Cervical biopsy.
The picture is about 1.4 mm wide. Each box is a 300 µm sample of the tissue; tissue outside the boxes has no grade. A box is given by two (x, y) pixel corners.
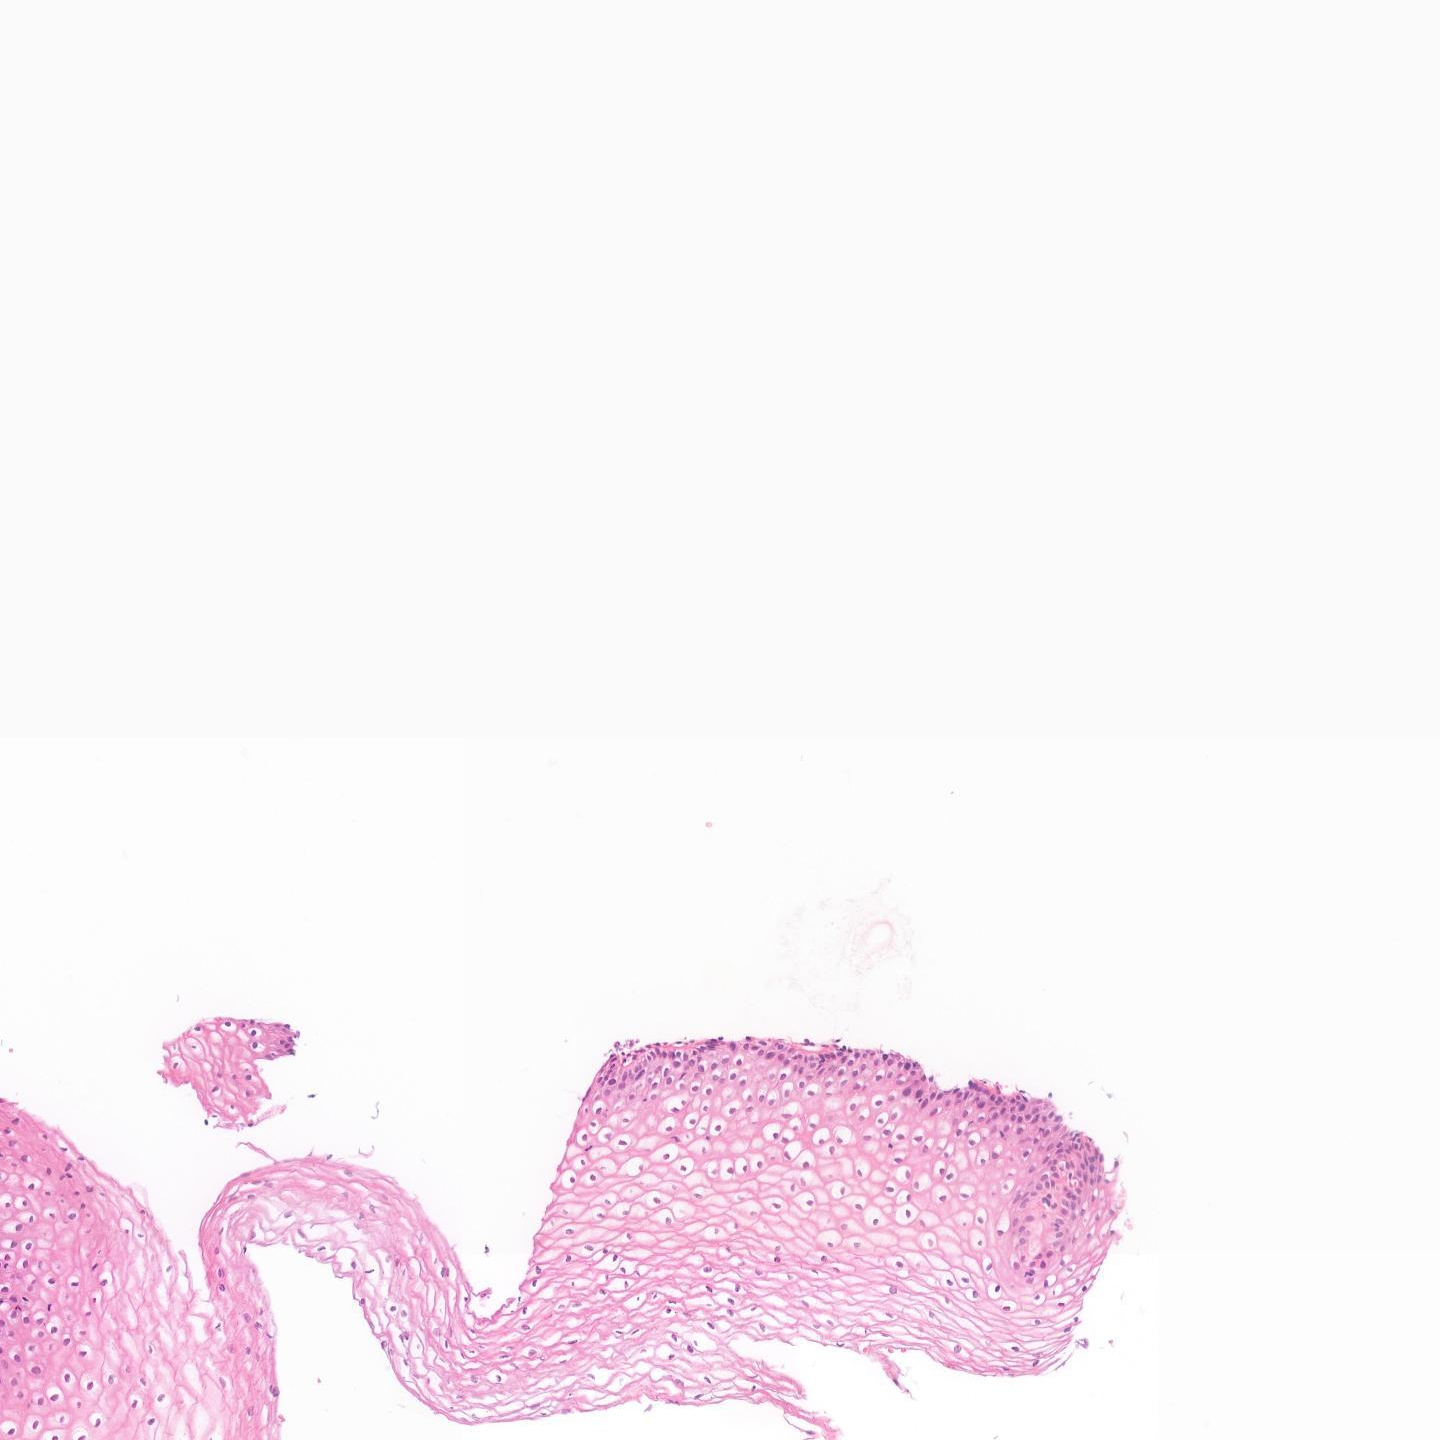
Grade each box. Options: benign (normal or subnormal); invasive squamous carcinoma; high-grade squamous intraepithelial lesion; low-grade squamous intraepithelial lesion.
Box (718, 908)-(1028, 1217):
Benign (normal or subnormal).